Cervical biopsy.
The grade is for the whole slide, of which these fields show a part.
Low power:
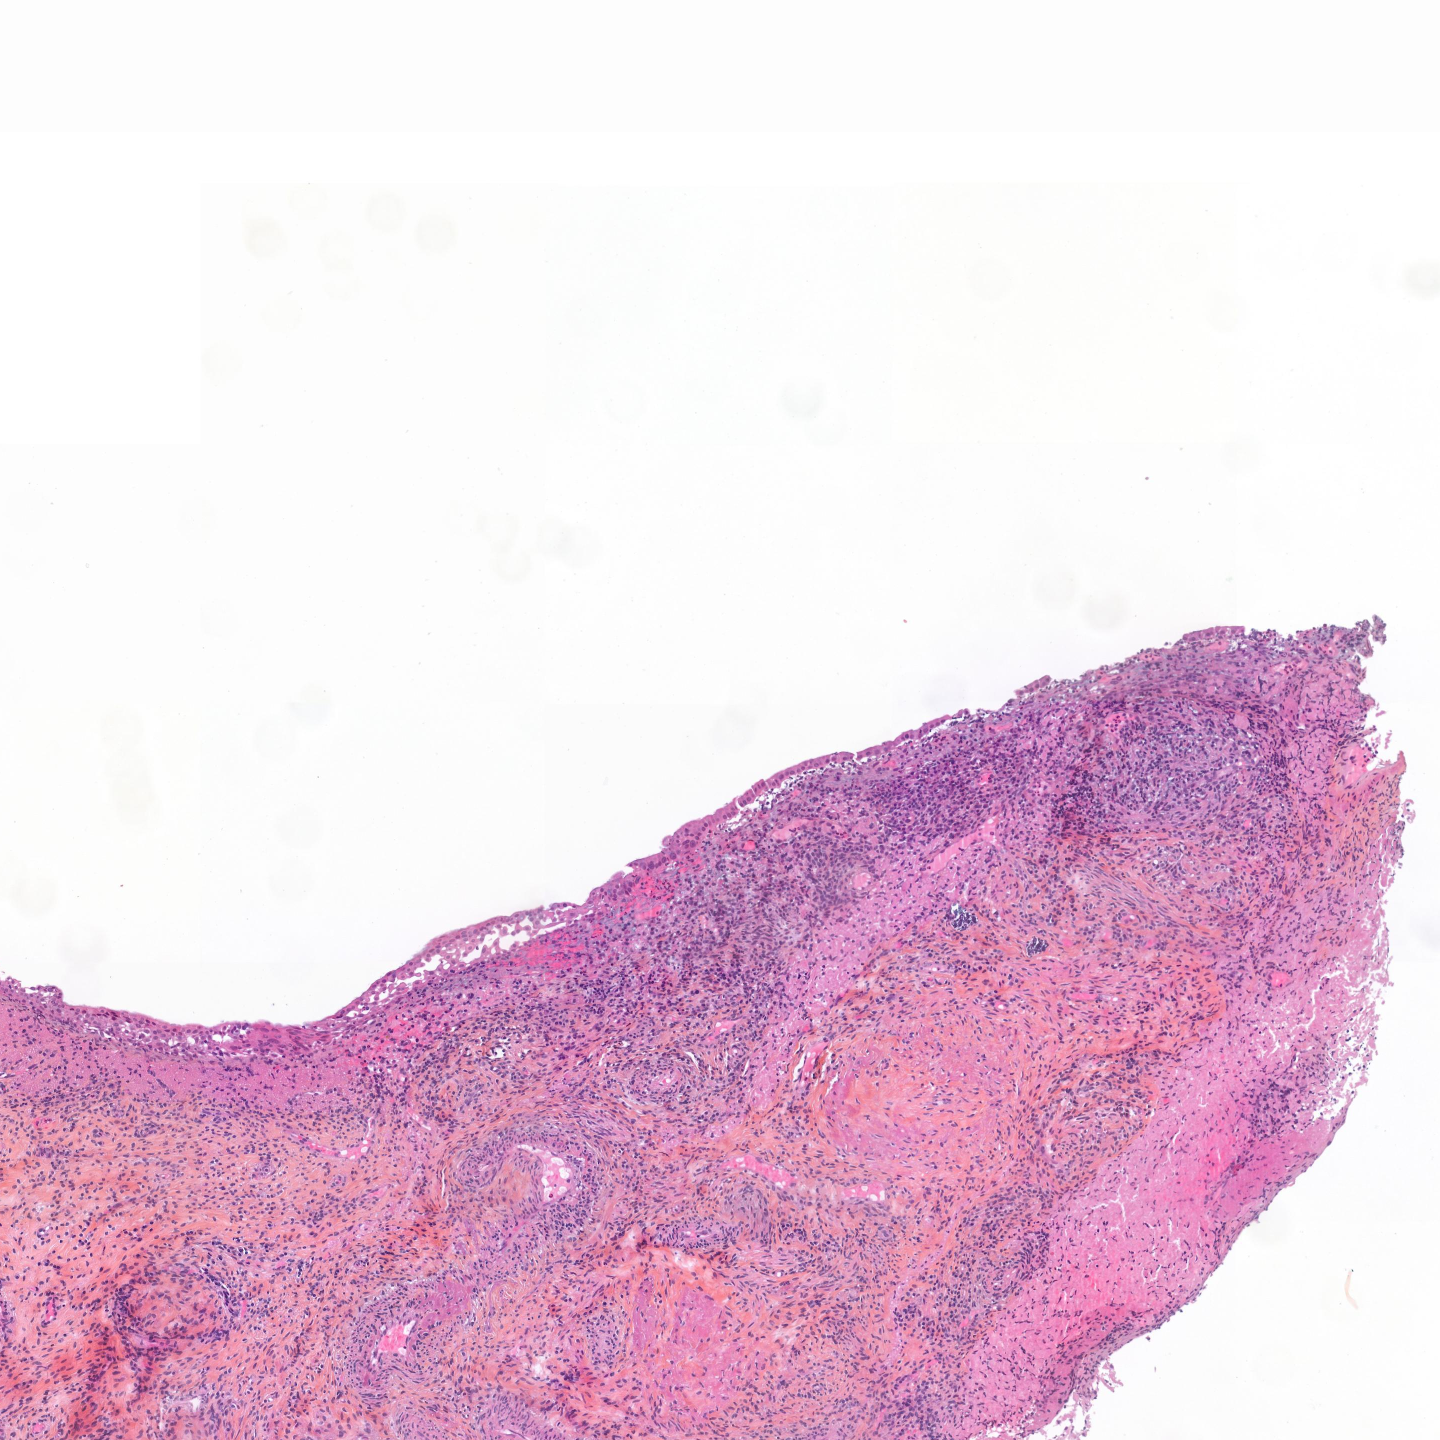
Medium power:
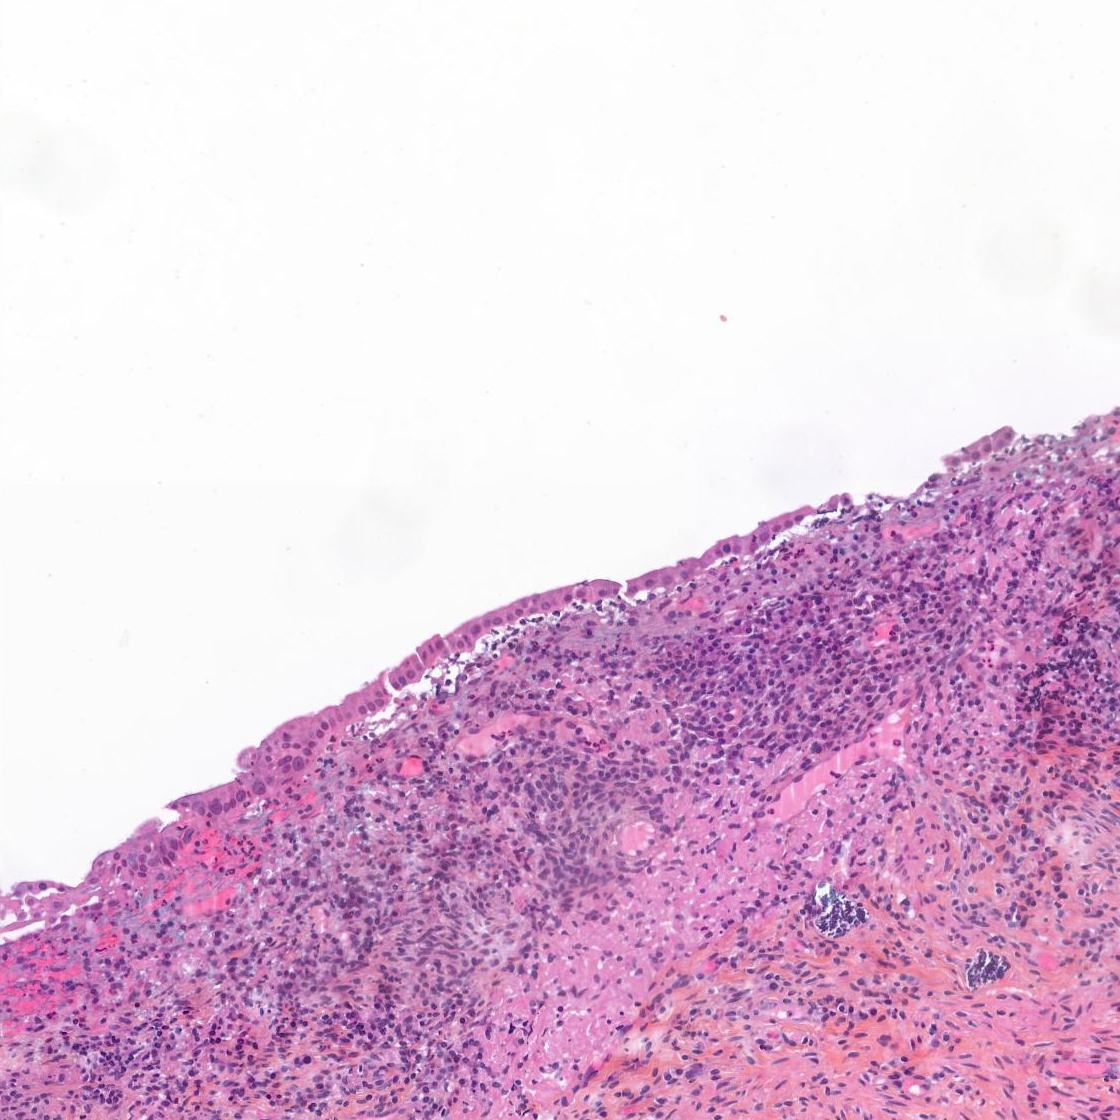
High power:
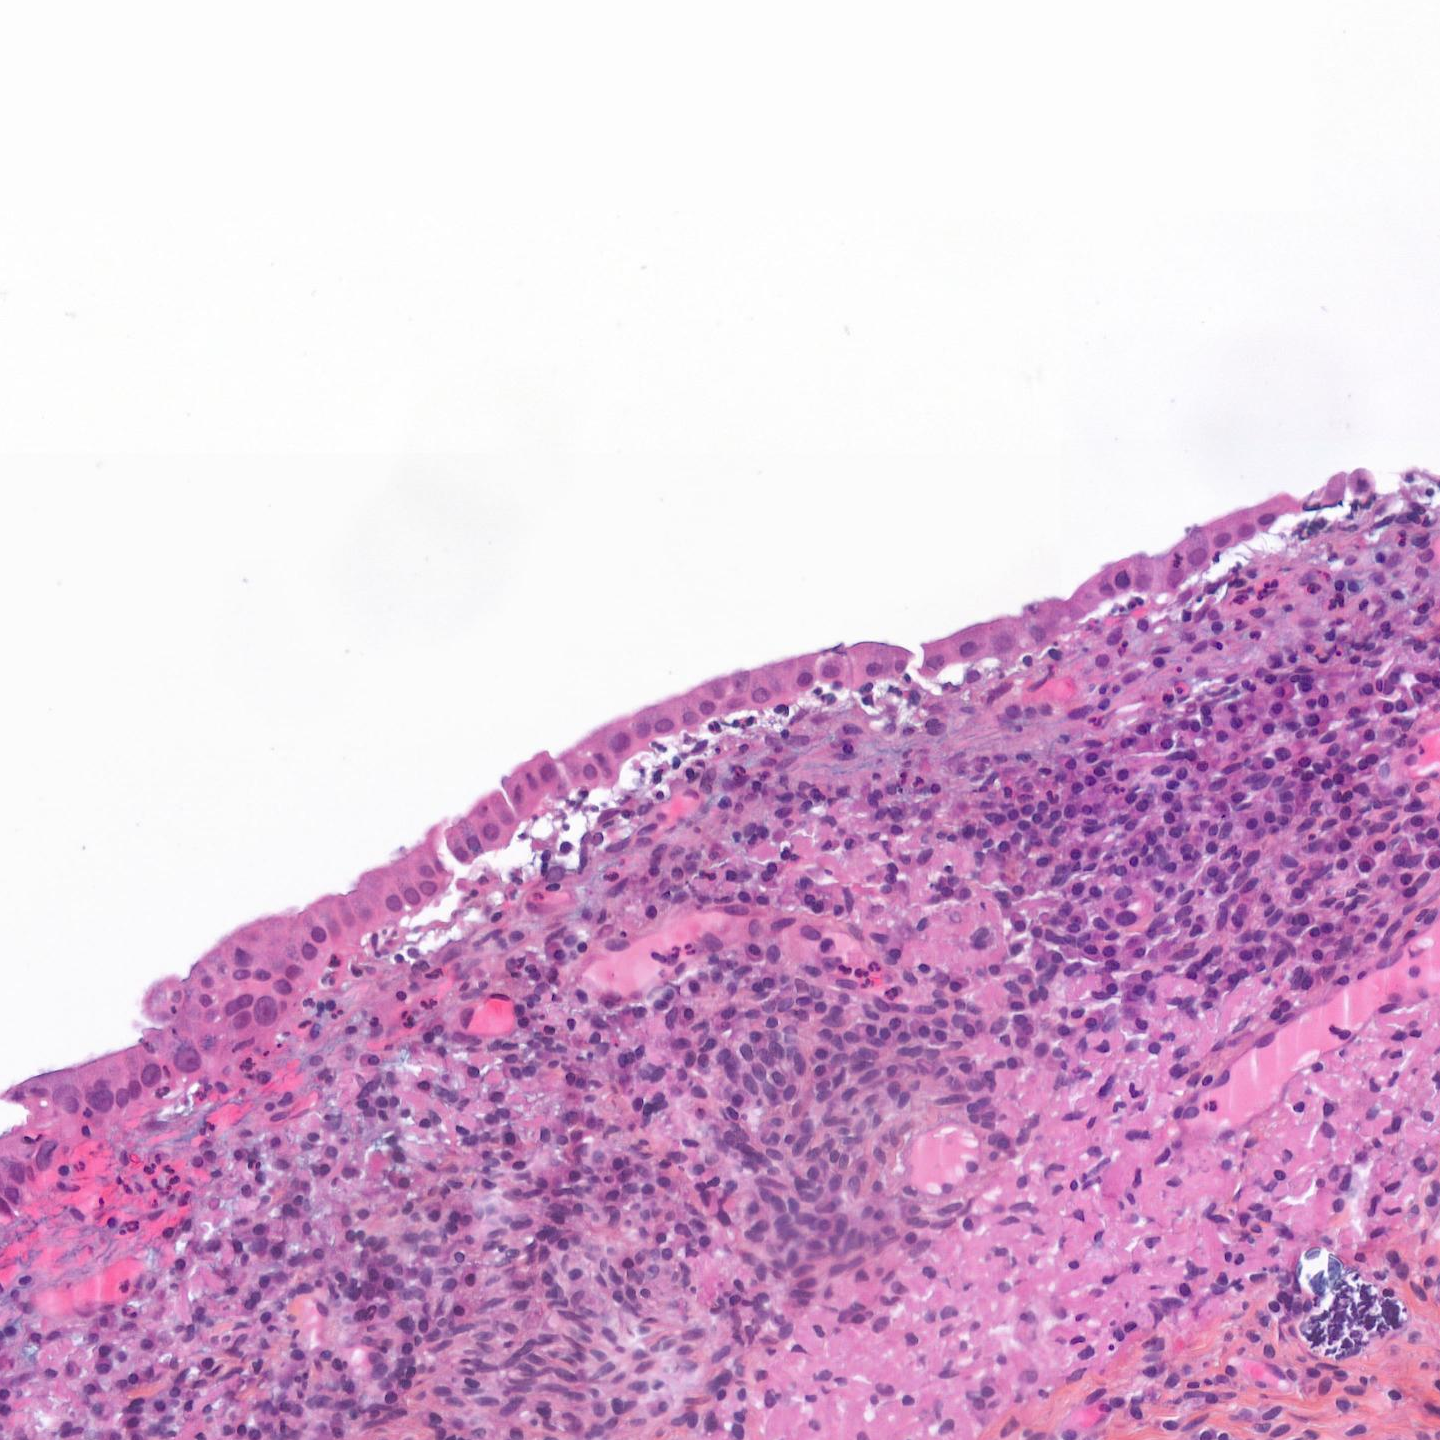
Most severe finding on the slide: benign (normal or subnormal).